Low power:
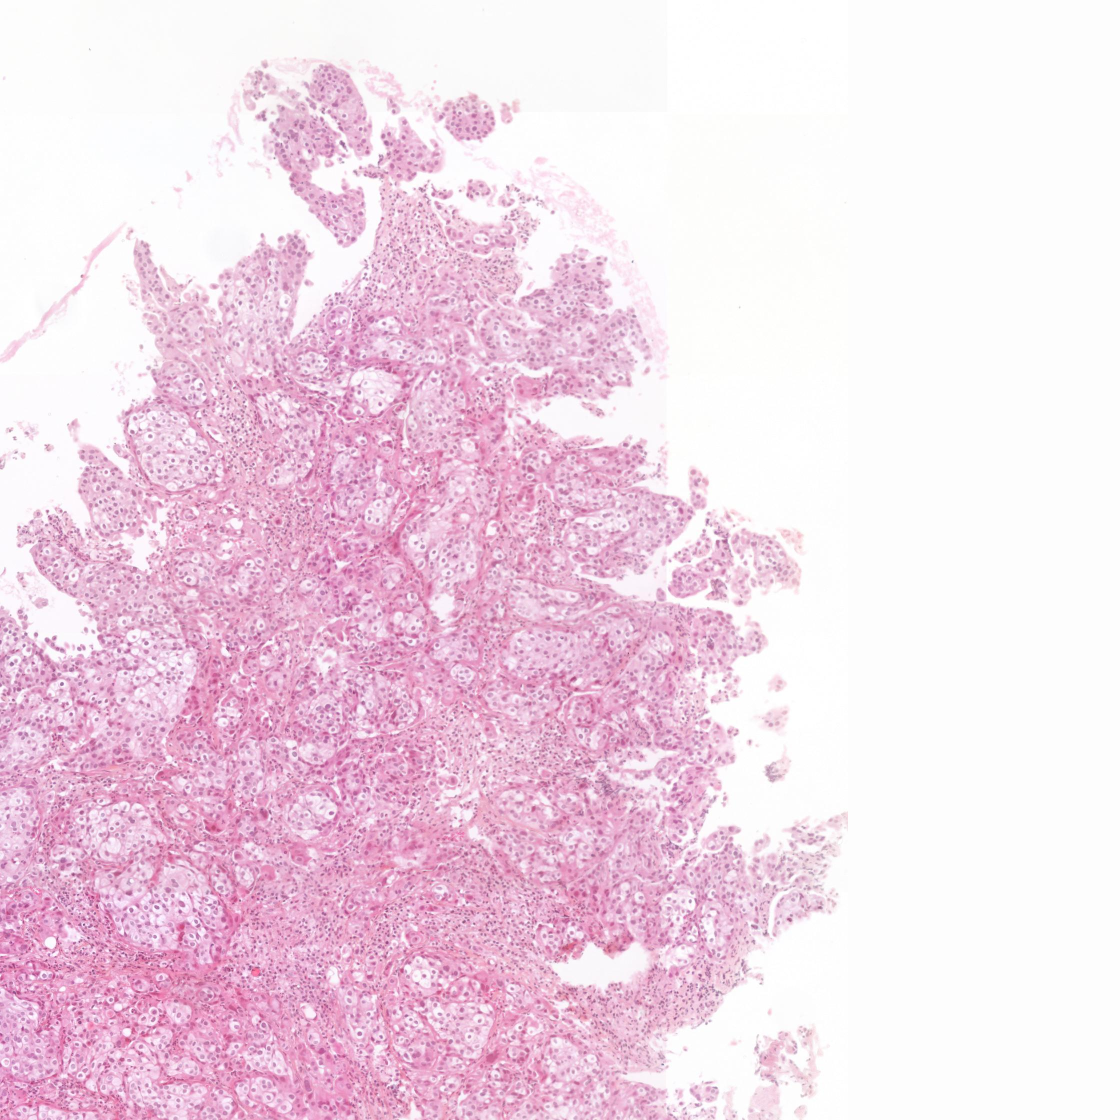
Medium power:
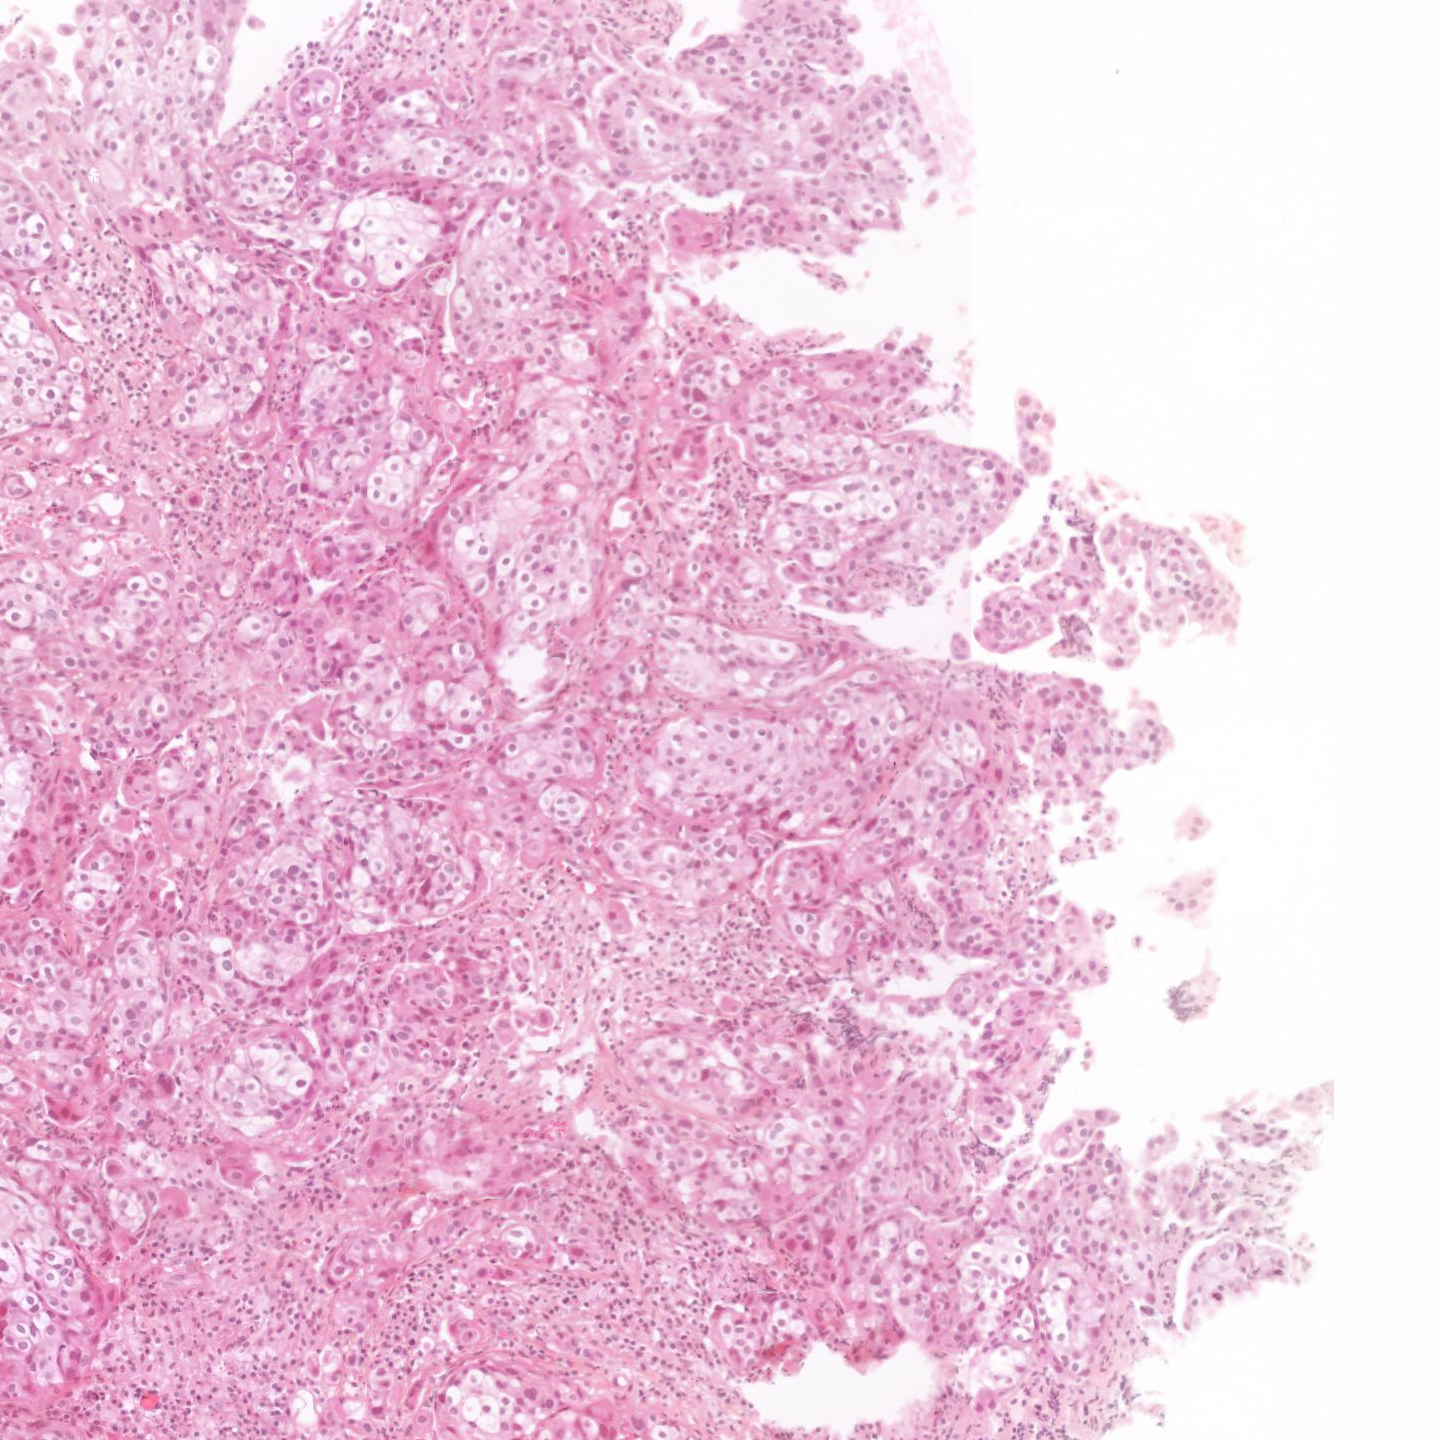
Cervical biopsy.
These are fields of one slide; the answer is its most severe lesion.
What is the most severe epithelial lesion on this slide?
Slide grade: invasive cancer (squamous carcinoma).